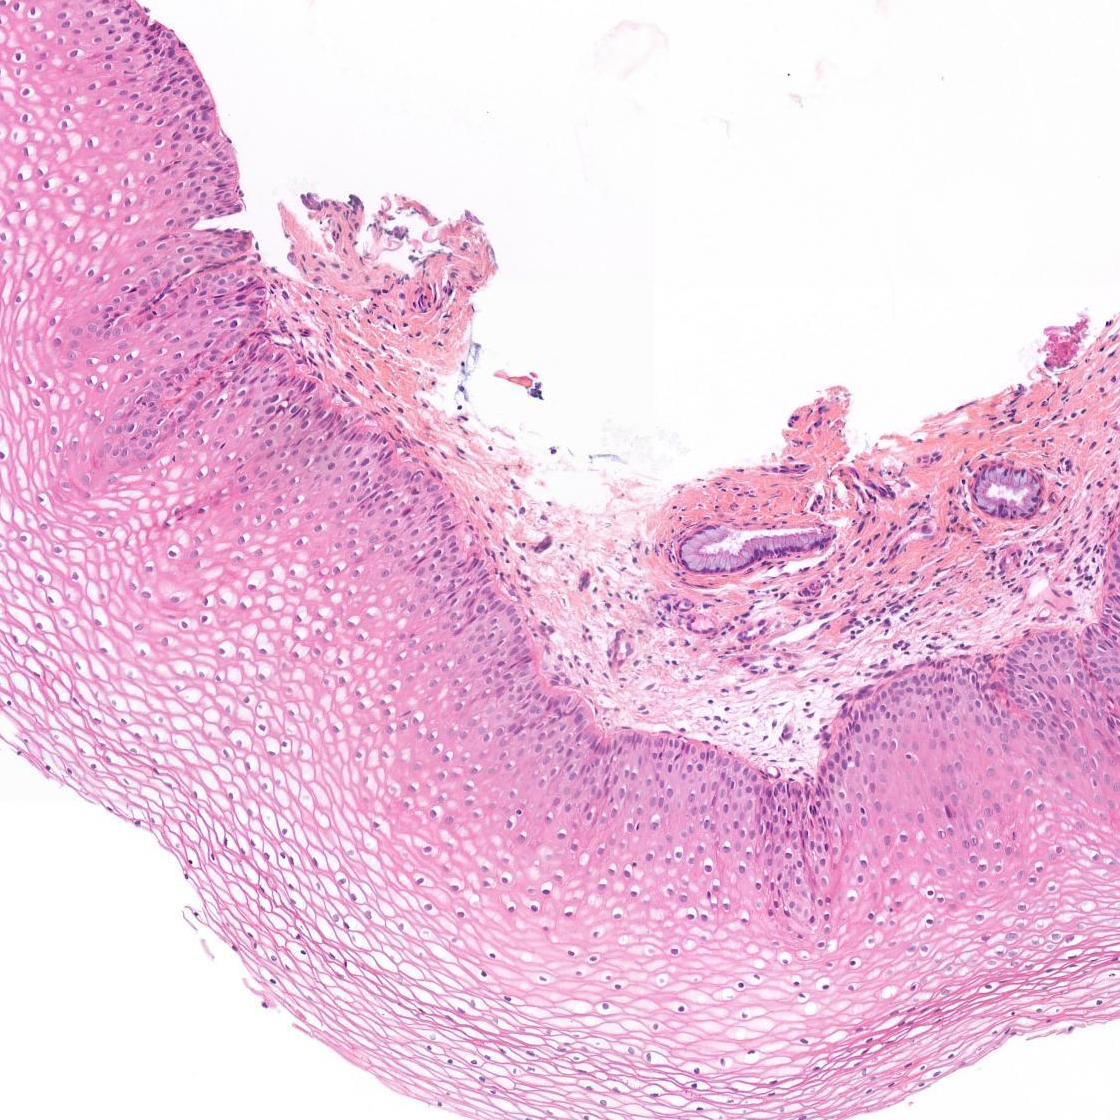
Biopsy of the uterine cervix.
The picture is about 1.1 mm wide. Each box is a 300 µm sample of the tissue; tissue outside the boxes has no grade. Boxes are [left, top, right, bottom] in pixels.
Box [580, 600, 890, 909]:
Benign.
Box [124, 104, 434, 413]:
Benign.